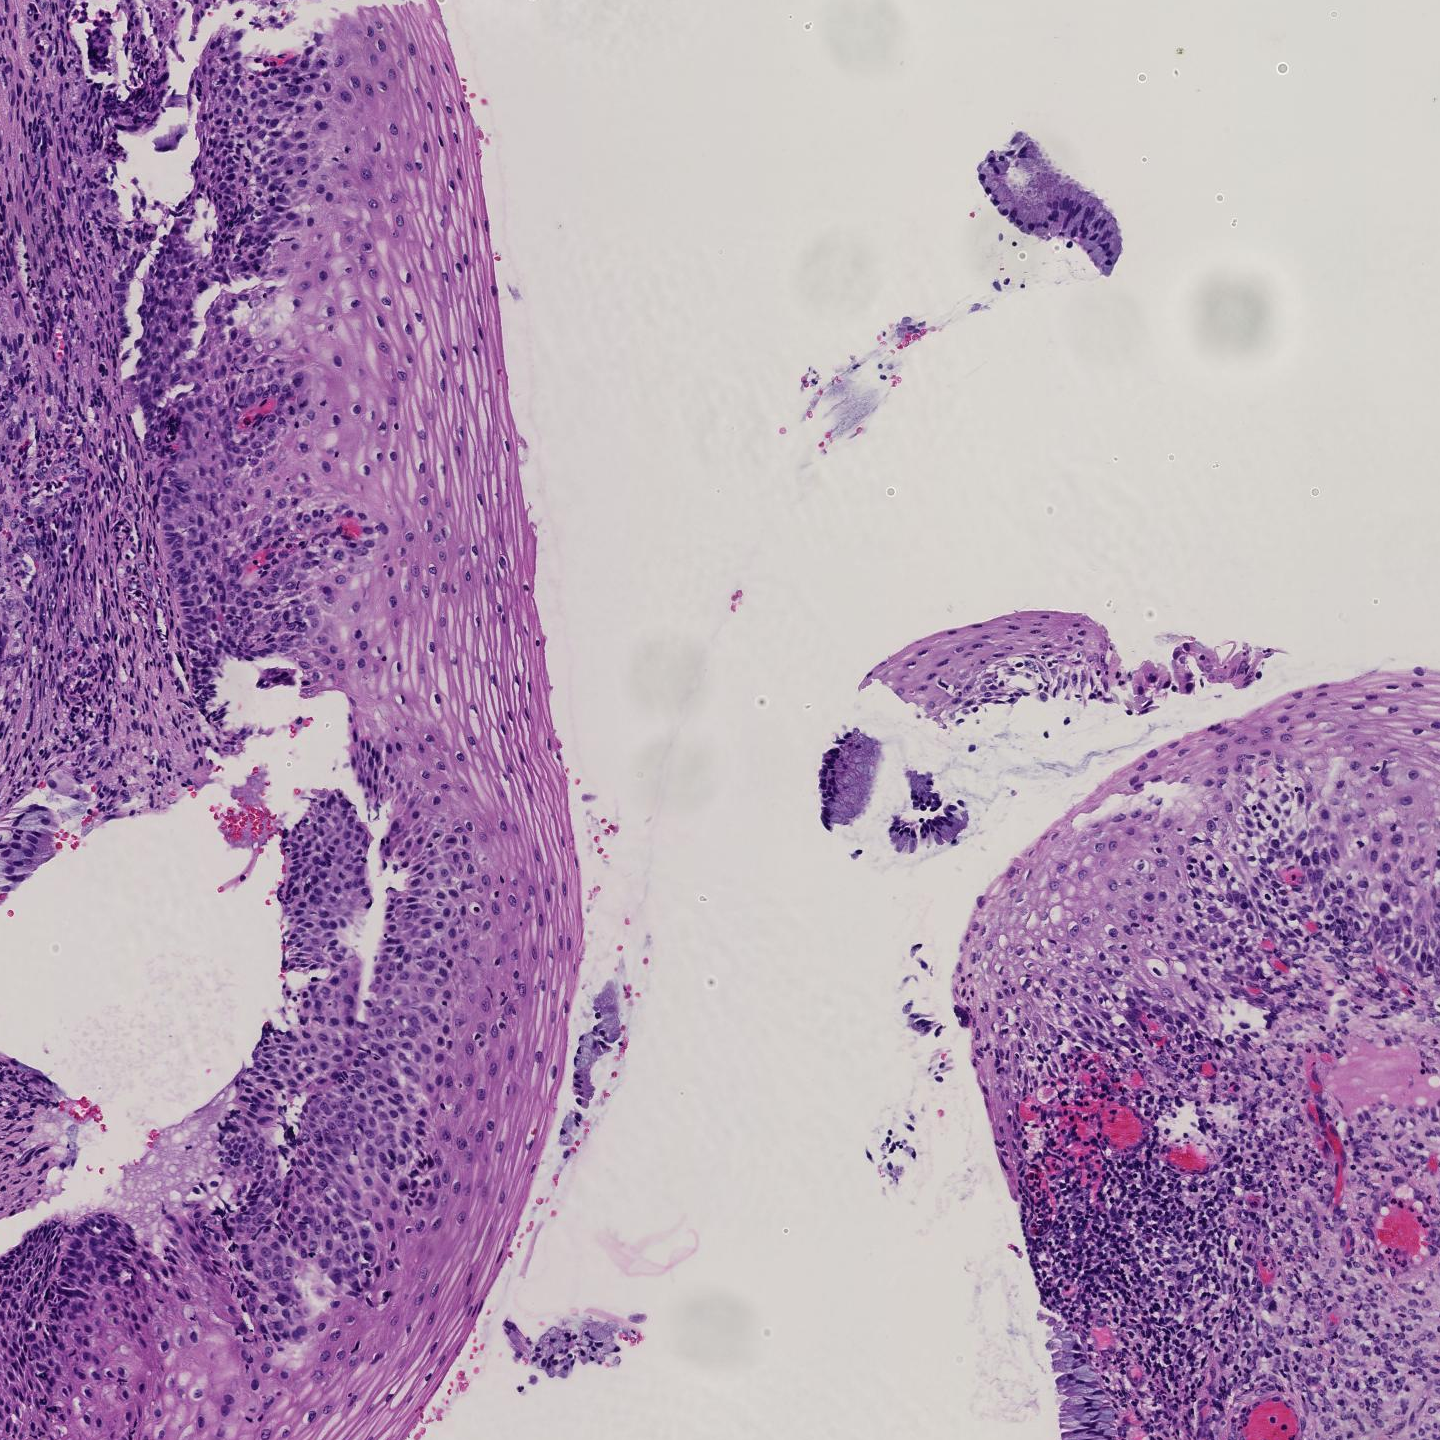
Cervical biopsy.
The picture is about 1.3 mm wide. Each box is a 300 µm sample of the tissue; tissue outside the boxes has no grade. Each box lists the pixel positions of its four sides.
LSIL (low-grade squamous intraepithelial lesion): left=967, top=798, right=1299, bottom=1129
Benign: left=167, top=36, right=499, bottom=367; left=355, top=640, right=687, bottom=971